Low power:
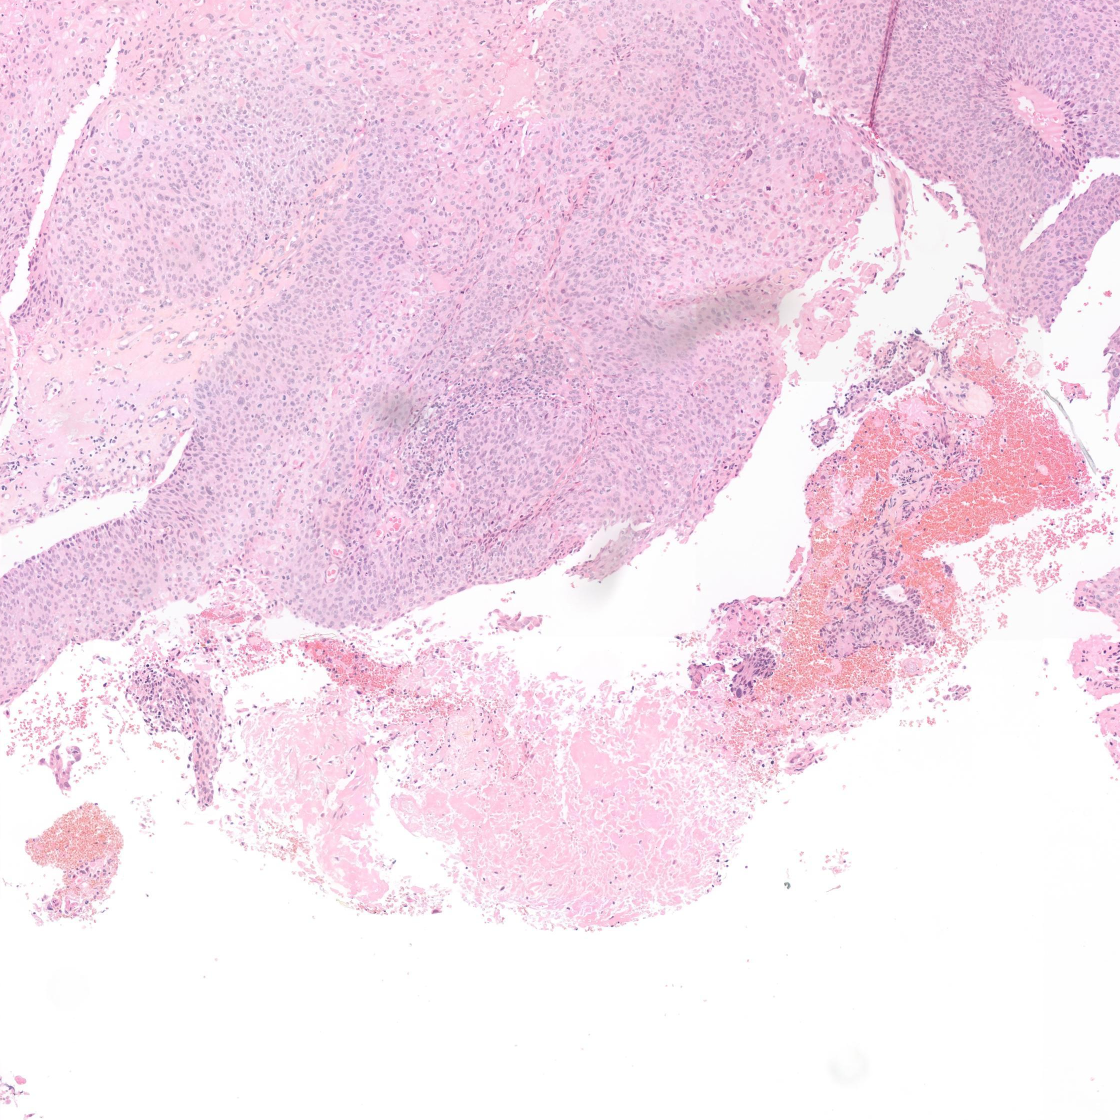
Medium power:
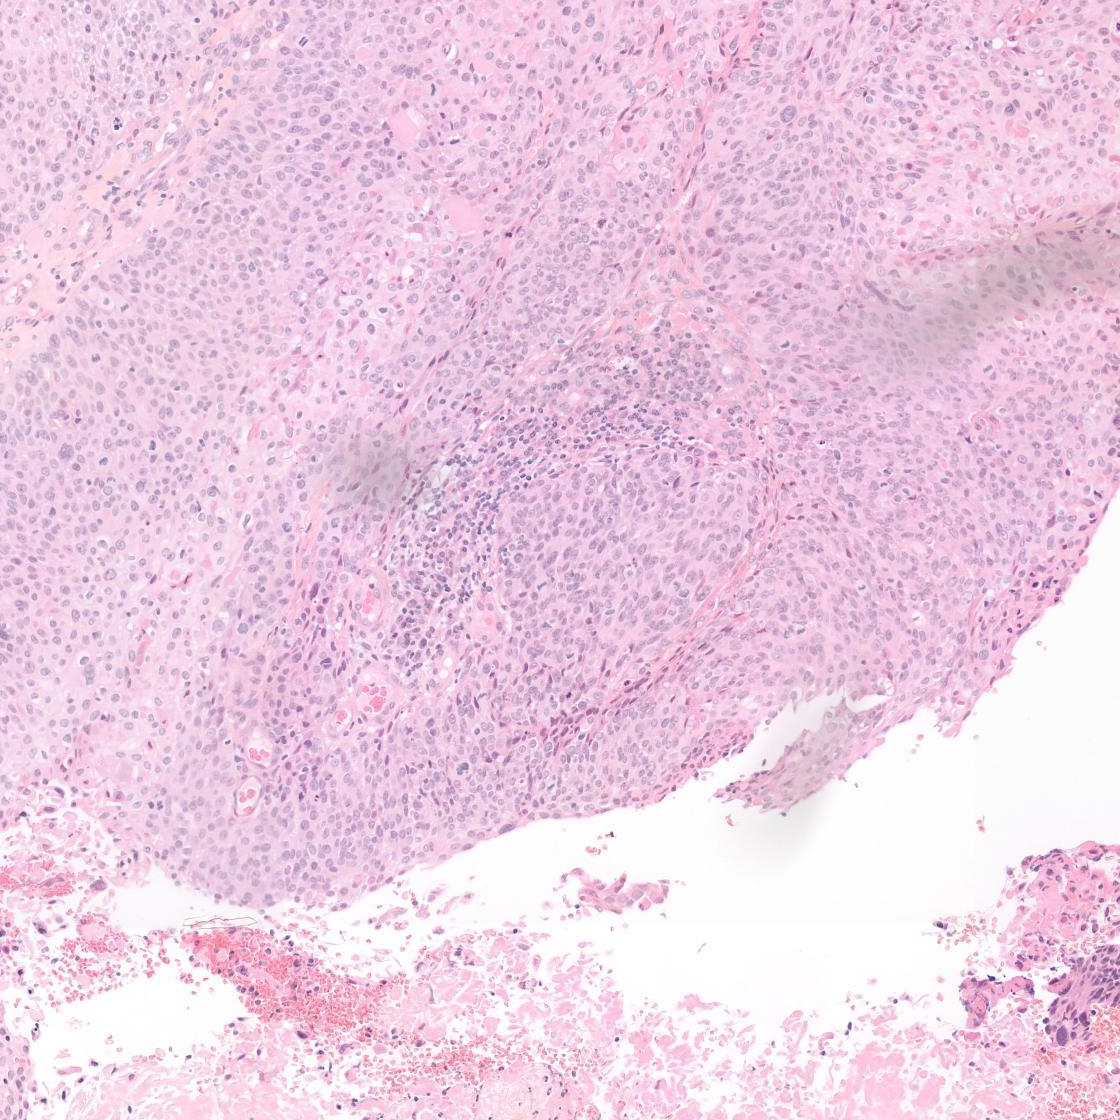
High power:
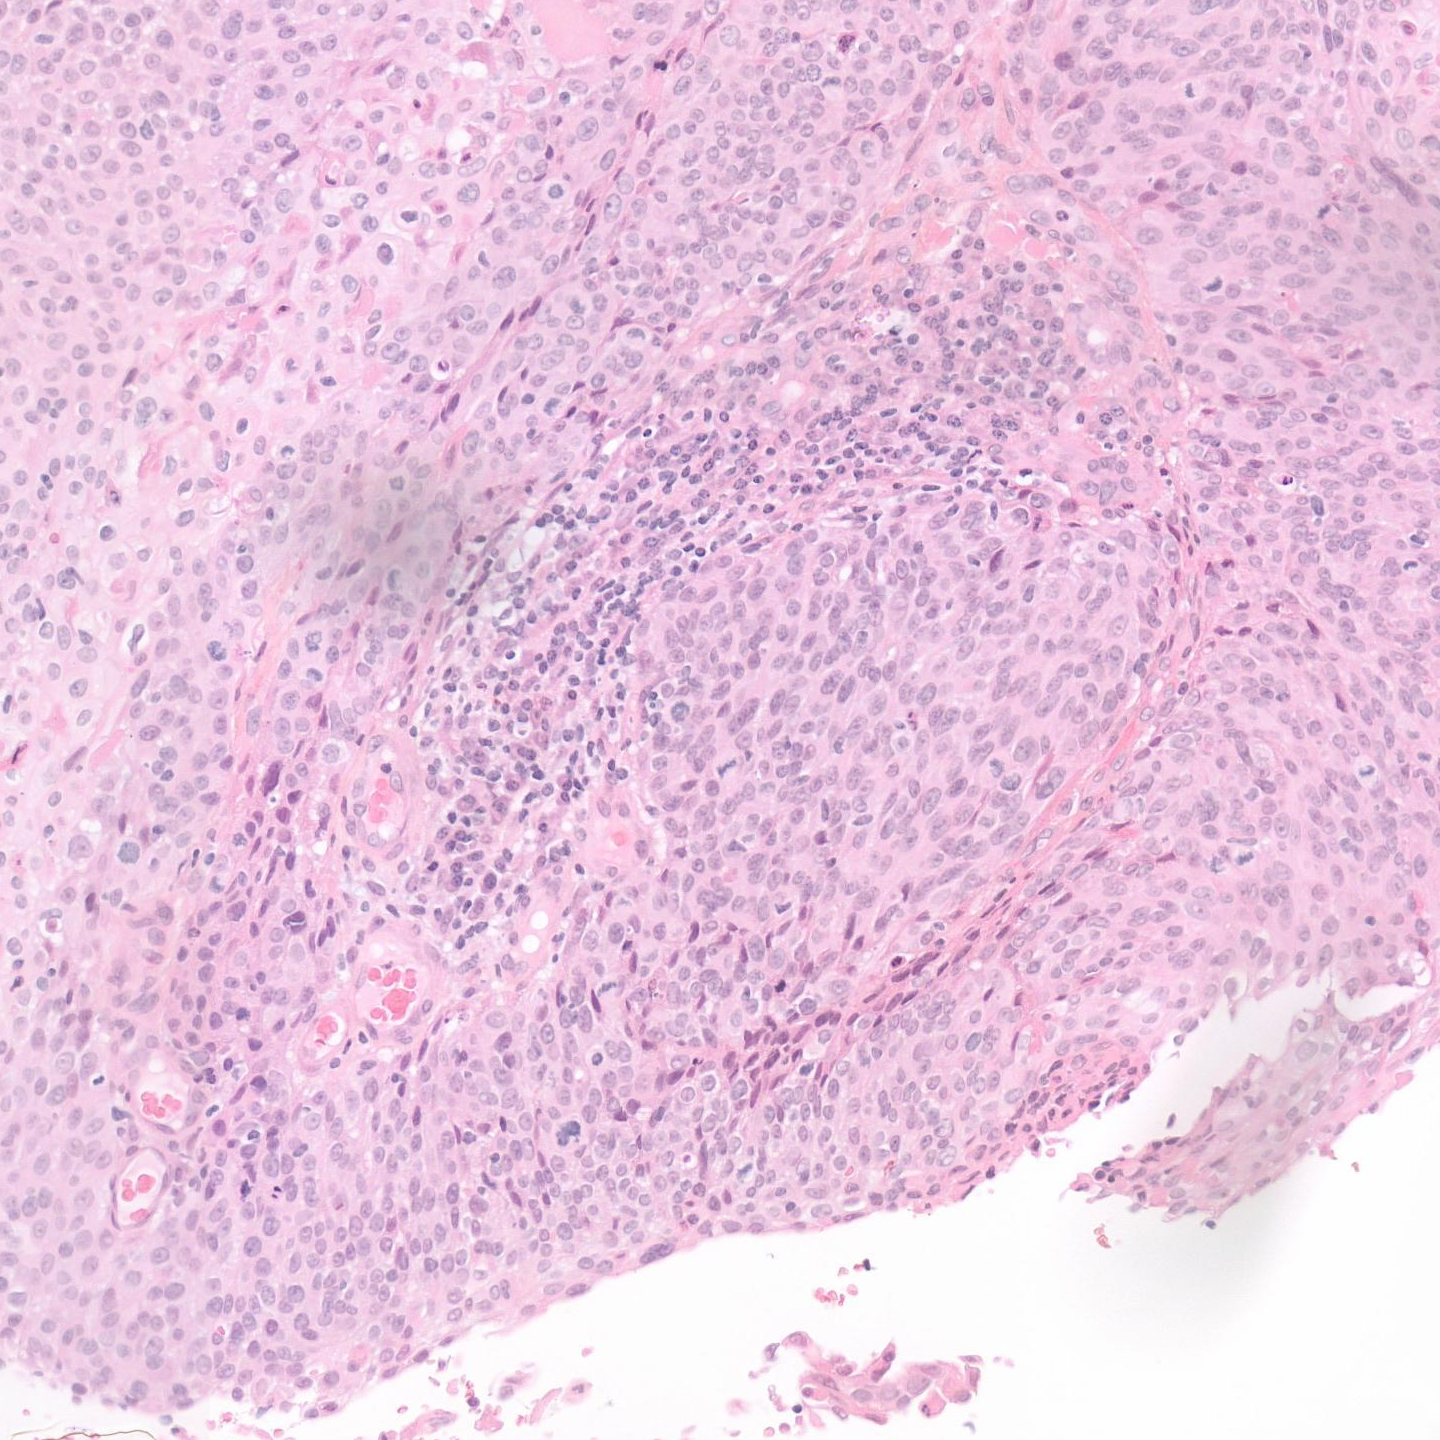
Biopsy of the uterine cervix.
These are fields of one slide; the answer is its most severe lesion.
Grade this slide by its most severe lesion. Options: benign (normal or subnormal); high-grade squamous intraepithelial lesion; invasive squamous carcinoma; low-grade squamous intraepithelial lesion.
Invasive squamous carcinoma.